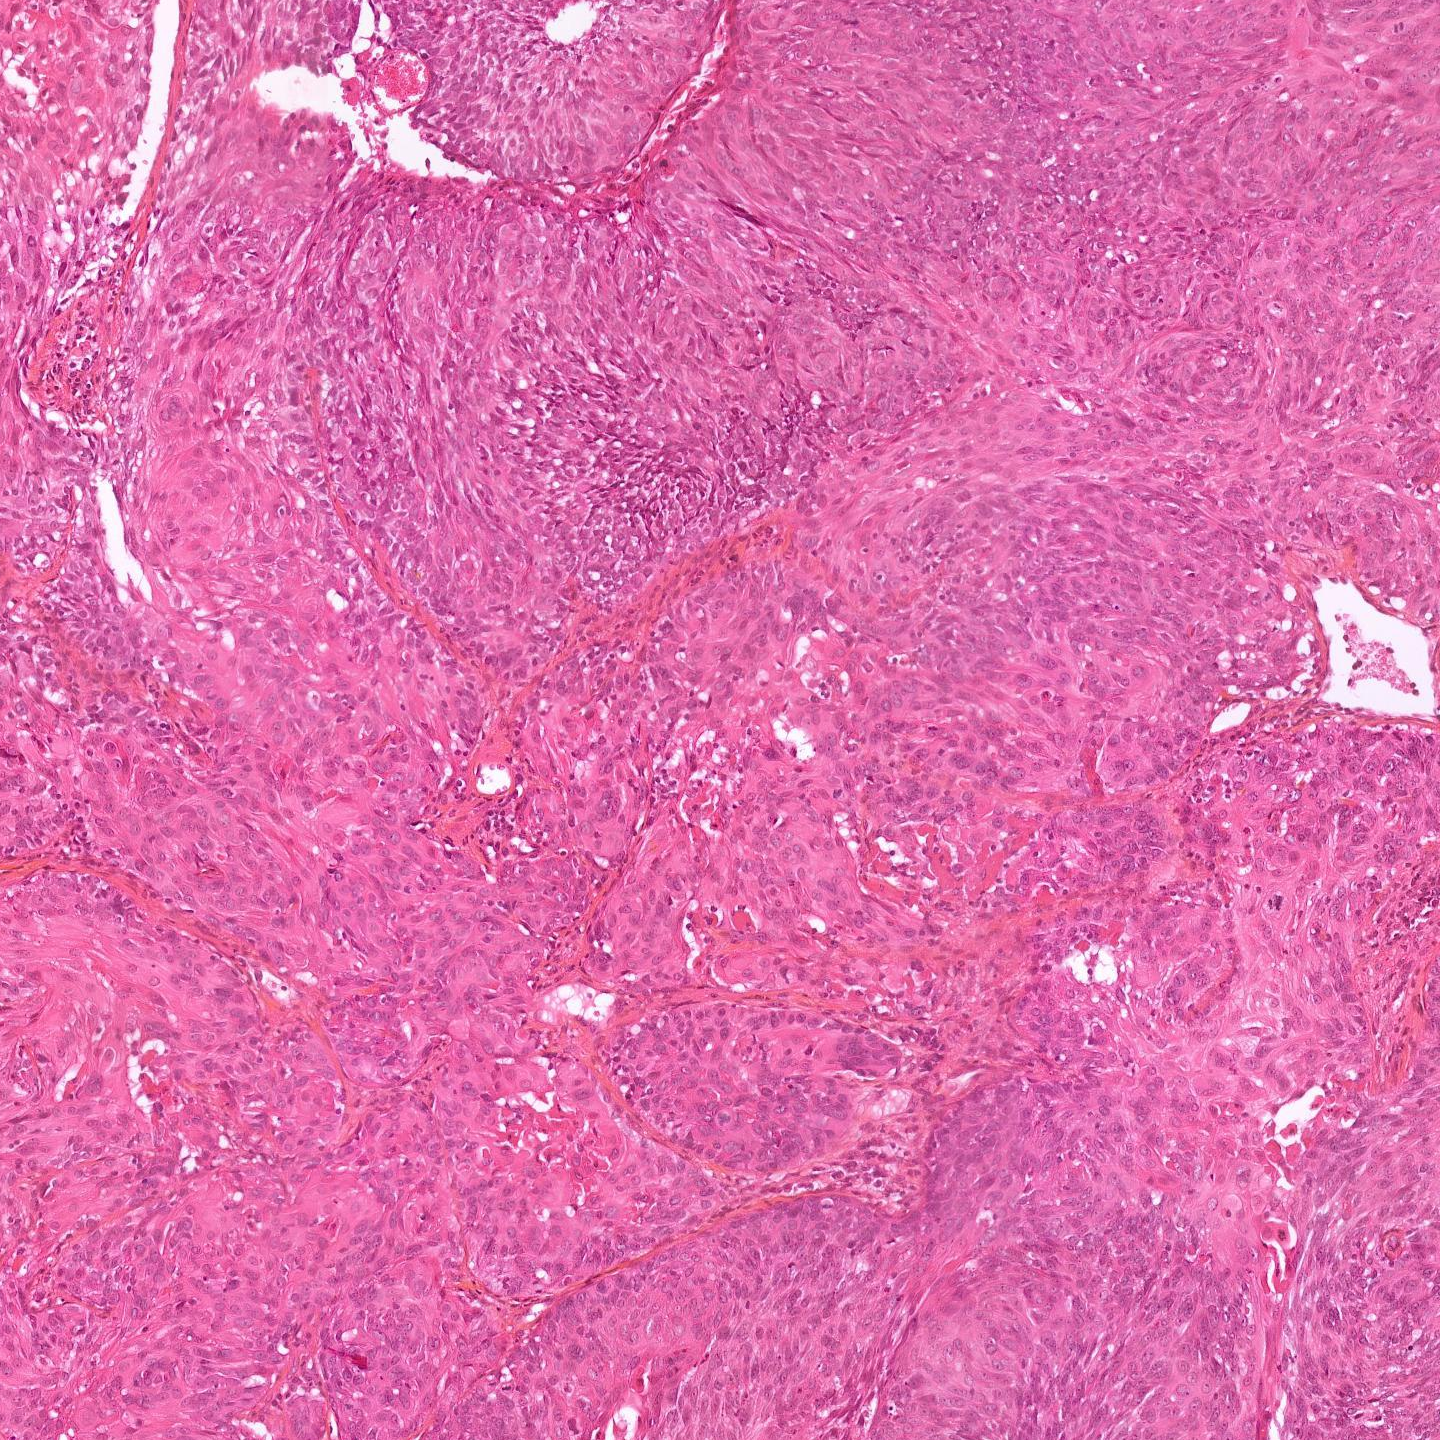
Cervical biopsy.
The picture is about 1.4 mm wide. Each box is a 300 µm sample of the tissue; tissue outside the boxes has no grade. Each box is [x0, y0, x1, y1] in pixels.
Invasive cancer (squamous carcinoma): [942, 635, 1251, 944]; [396, 896, 705, 1205]